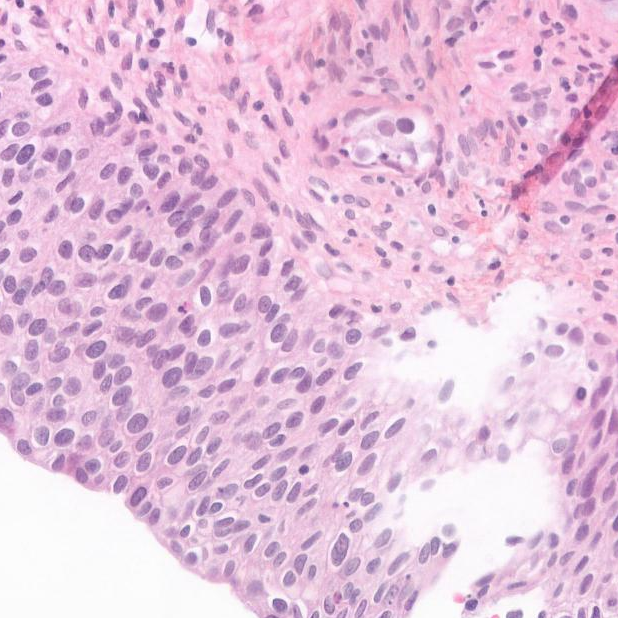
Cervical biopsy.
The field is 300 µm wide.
High-grade squamous intraepithelial lesion.